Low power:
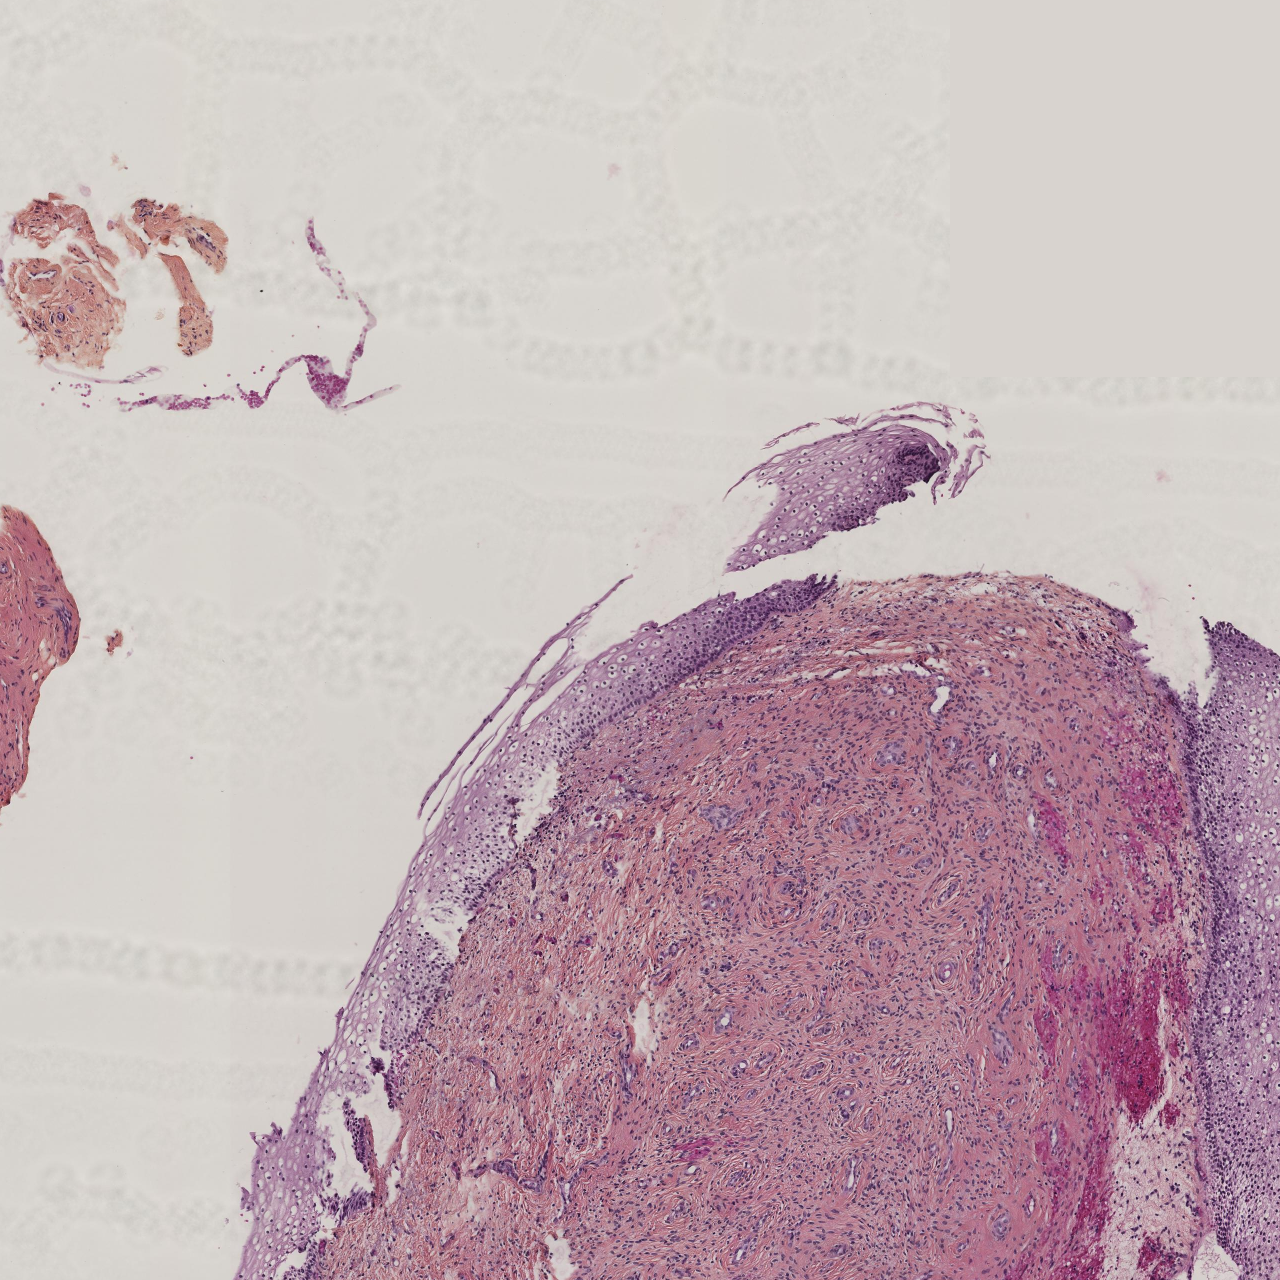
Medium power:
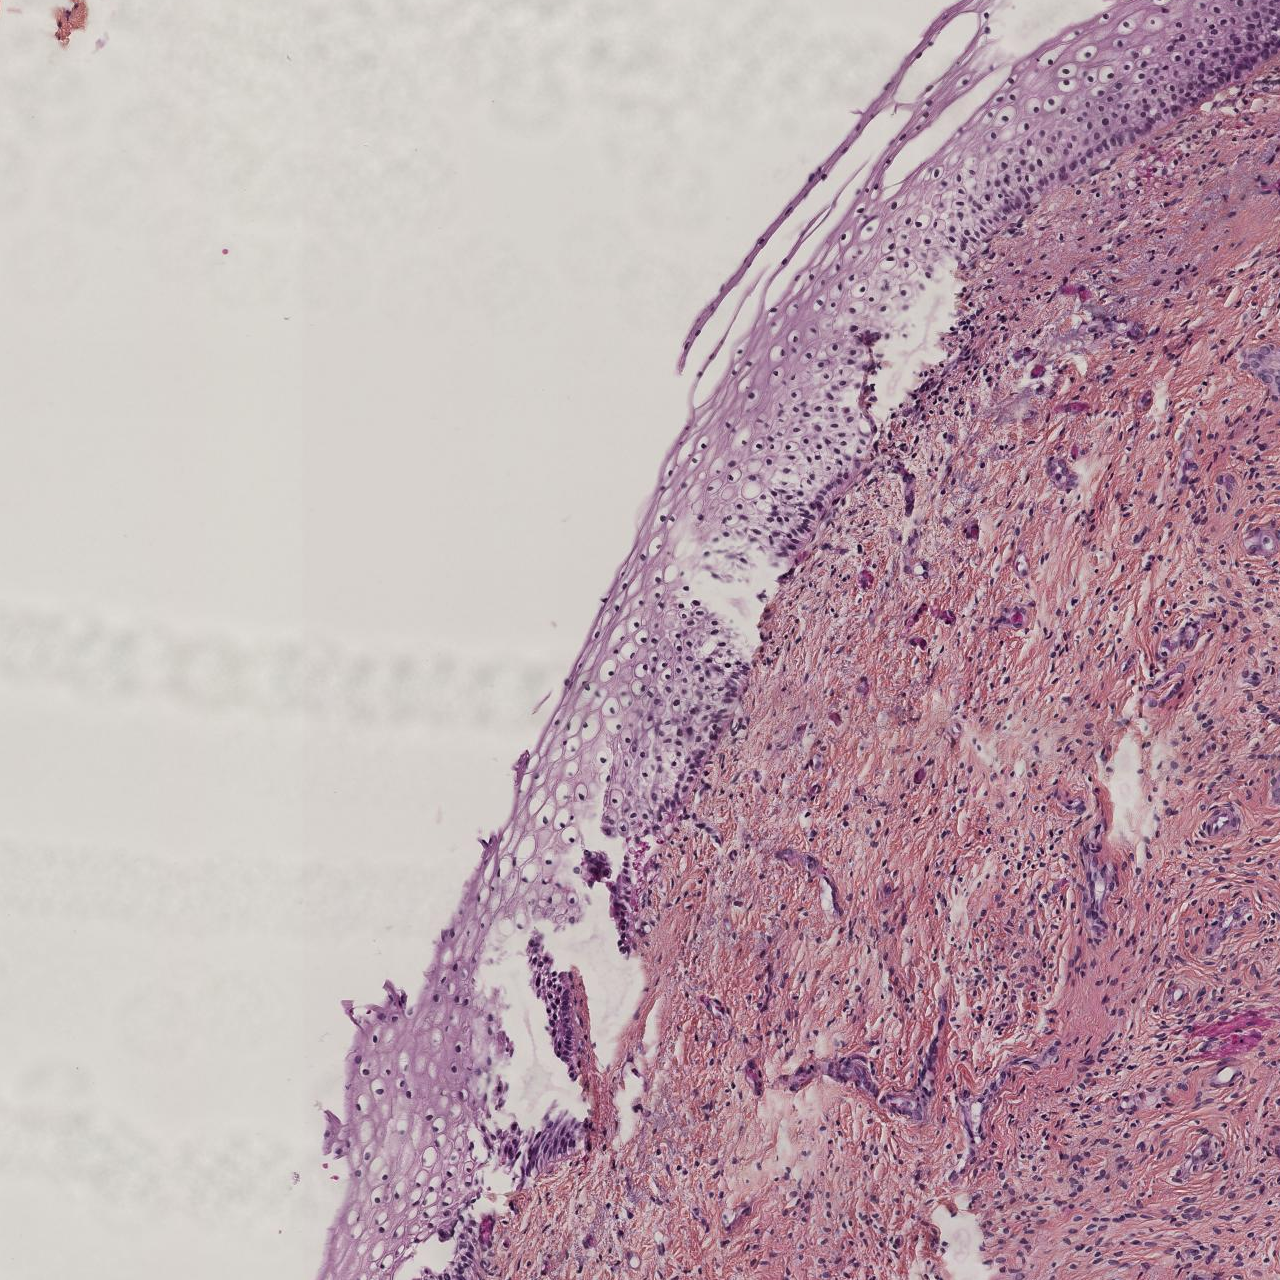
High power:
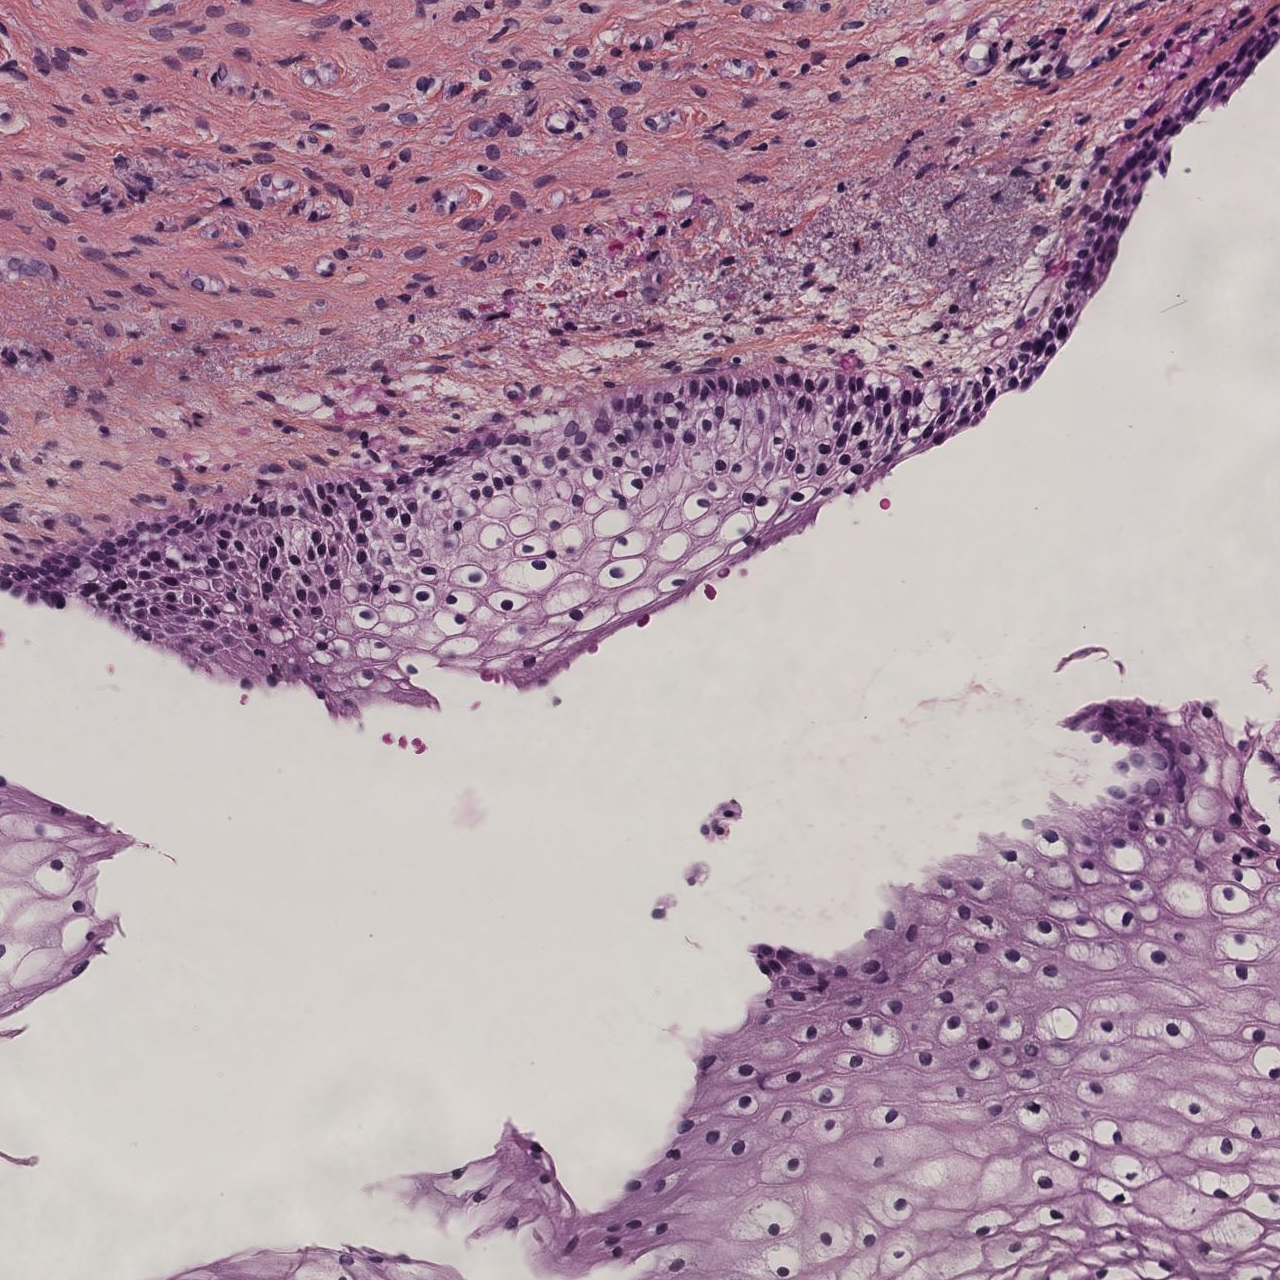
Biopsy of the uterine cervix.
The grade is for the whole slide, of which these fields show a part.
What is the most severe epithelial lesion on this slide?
Most severe finding on the slide: benign.